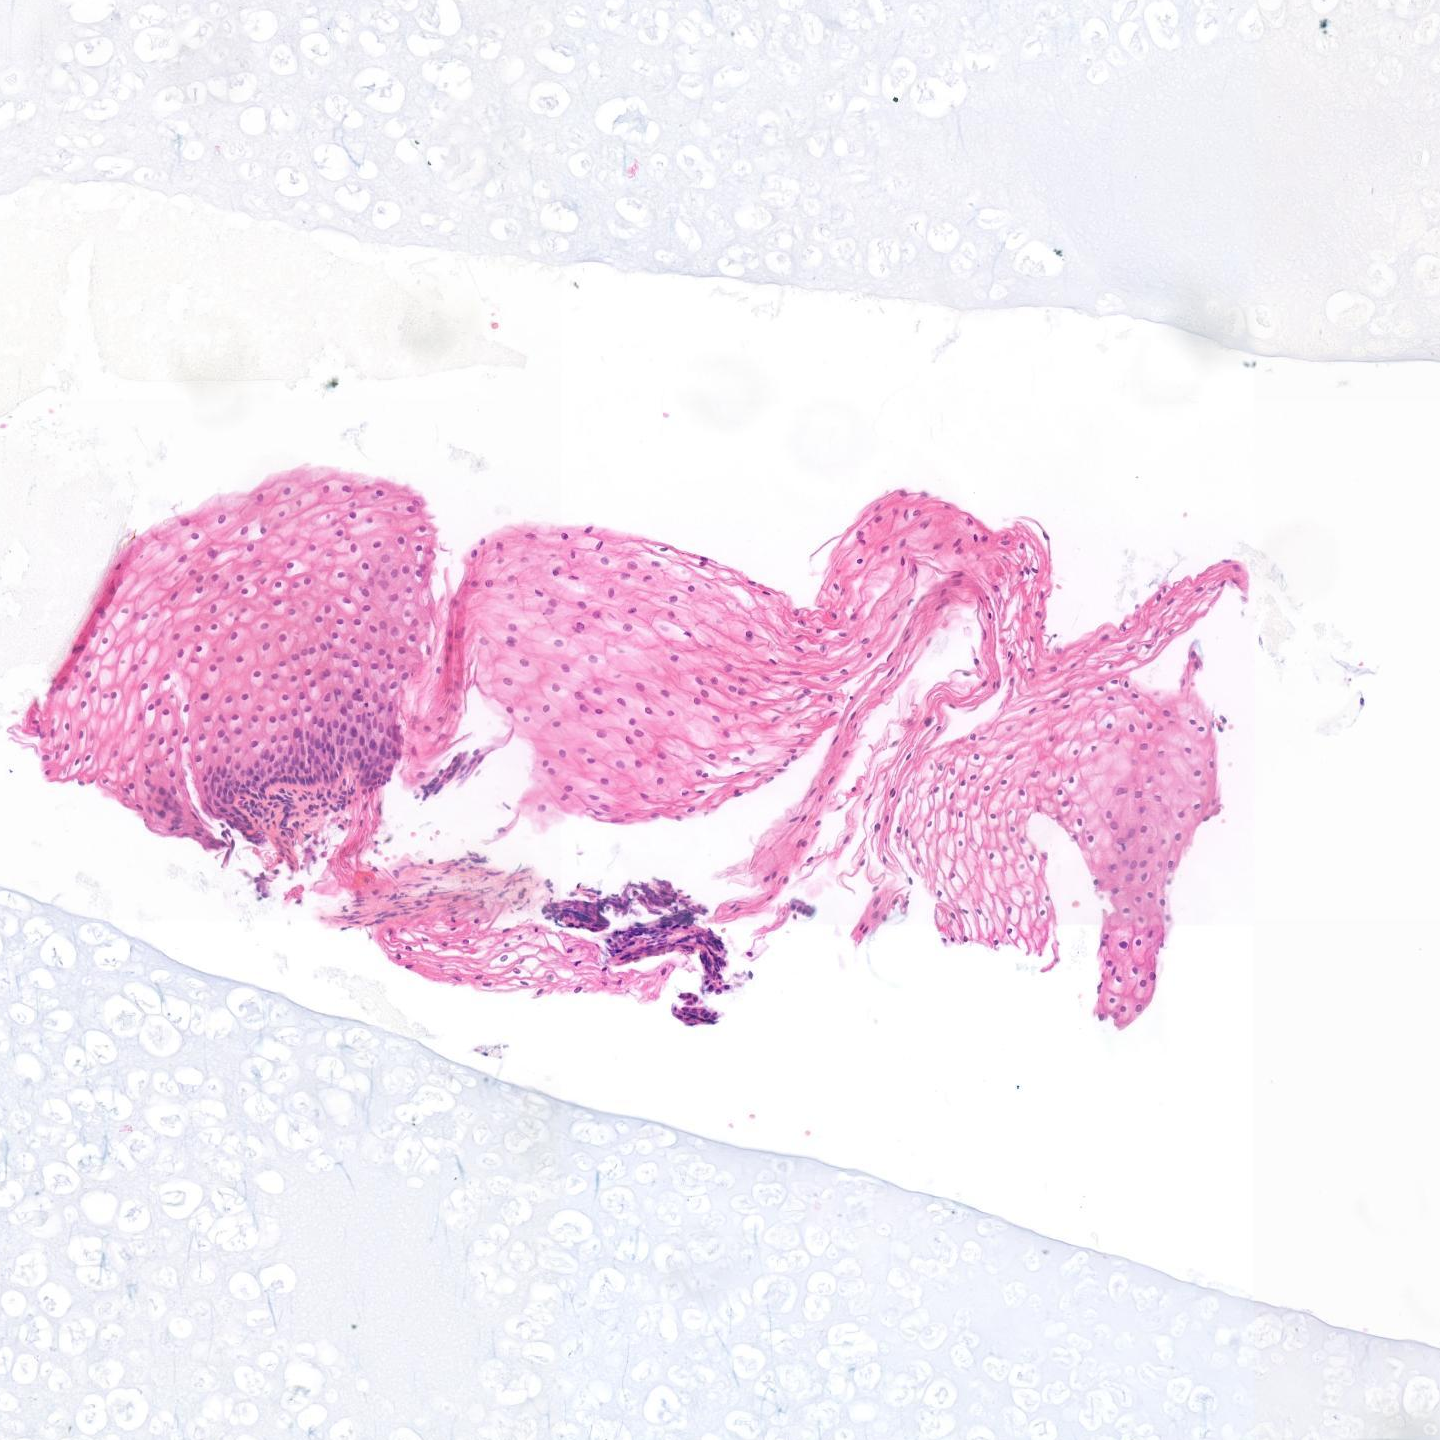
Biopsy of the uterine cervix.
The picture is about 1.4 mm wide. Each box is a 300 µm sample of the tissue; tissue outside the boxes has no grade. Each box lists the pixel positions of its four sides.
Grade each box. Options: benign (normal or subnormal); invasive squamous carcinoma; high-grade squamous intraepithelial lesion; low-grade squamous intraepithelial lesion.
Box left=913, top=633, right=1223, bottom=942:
Benign (normal or subnormal).
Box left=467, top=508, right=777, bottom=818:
Benign (normal or subnormal).
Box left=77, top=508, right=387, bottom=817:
Benign (normal or subnormal).